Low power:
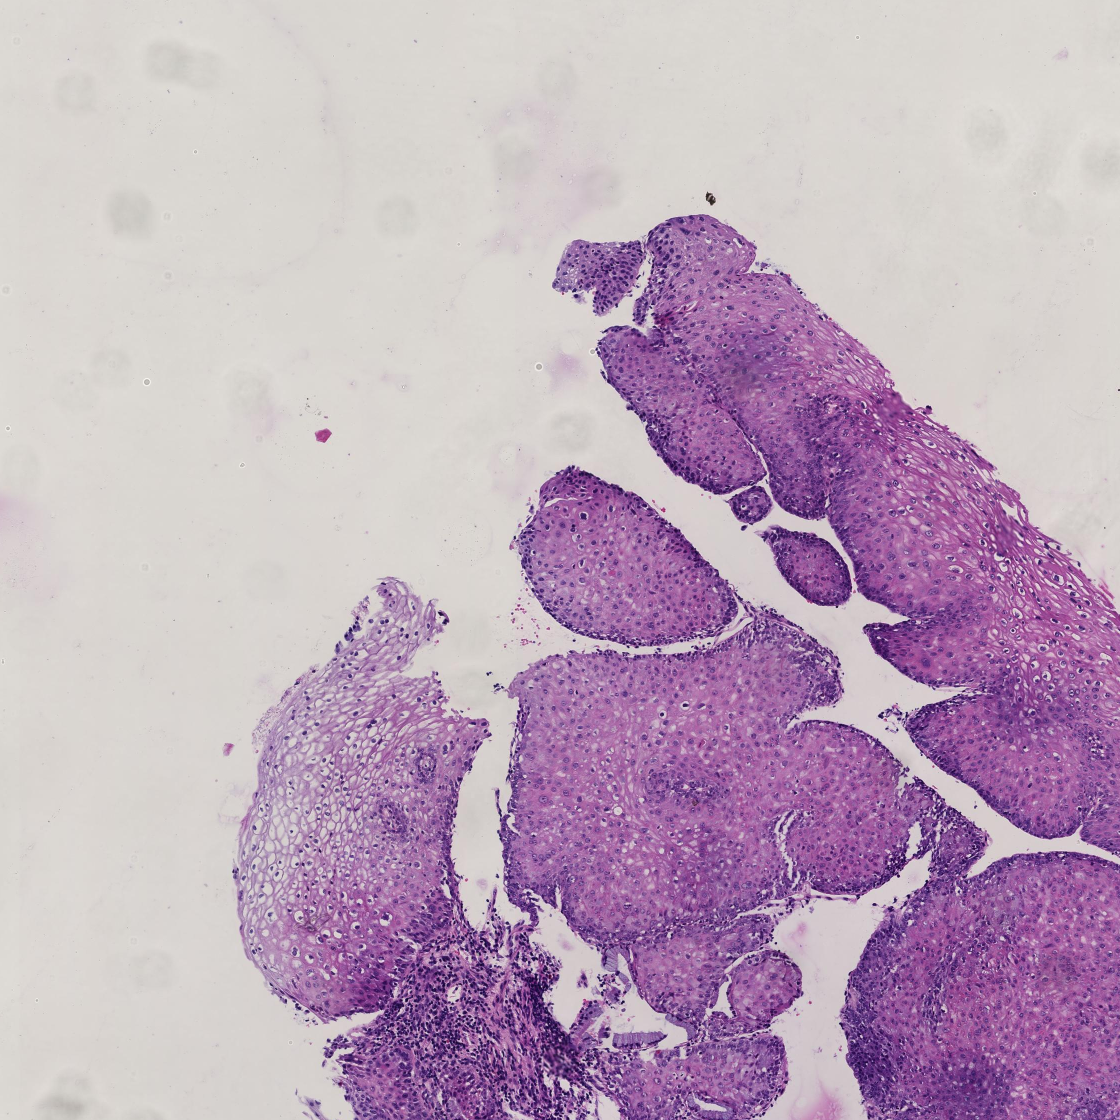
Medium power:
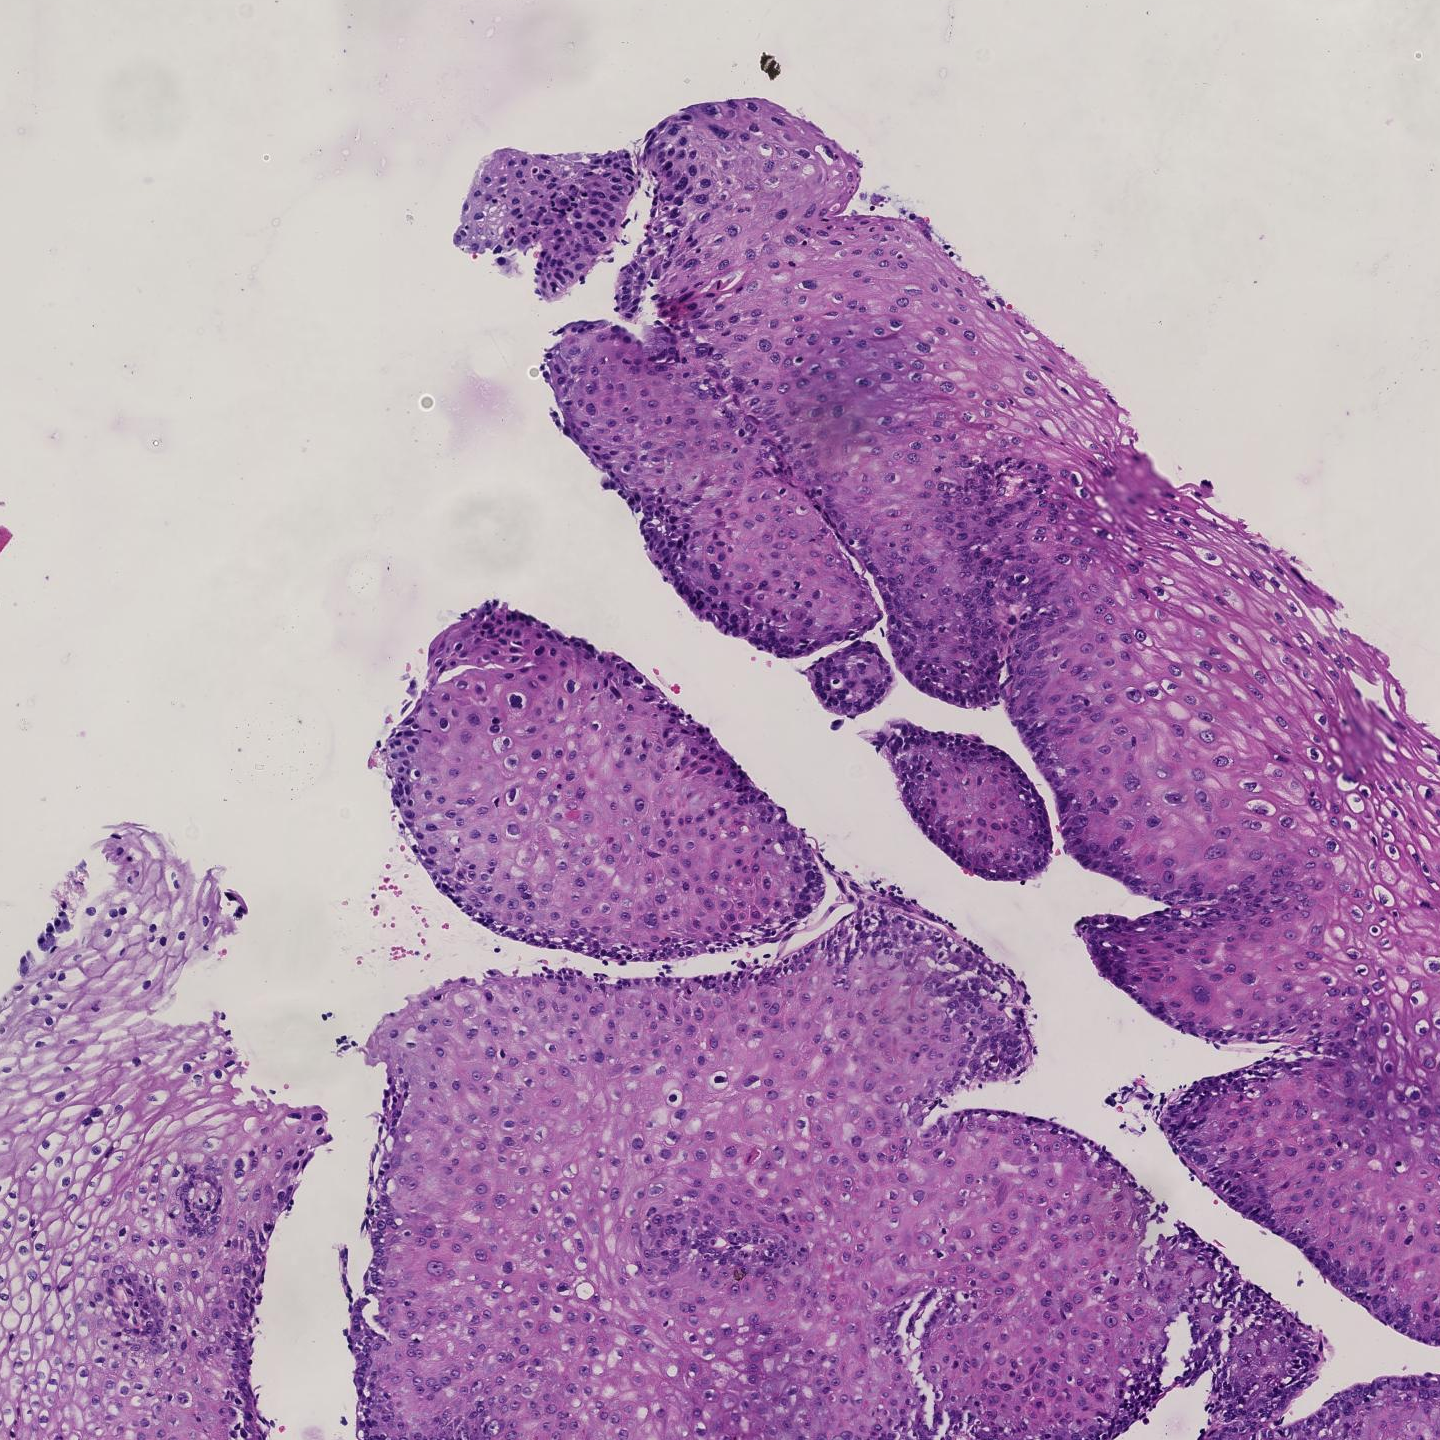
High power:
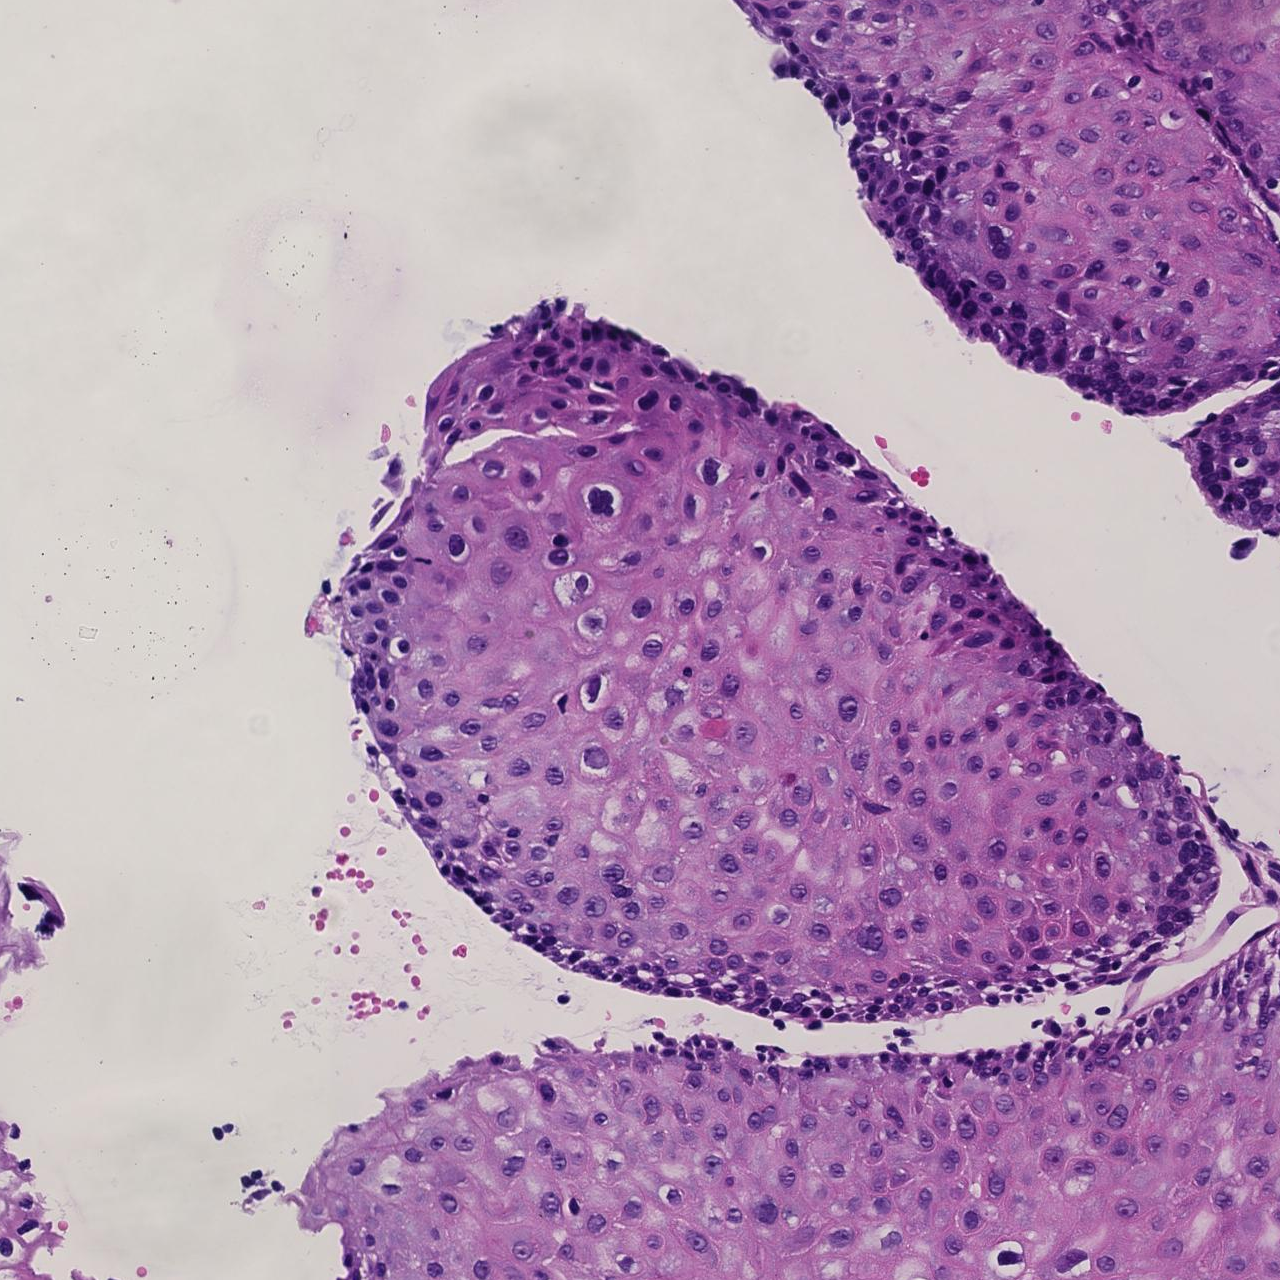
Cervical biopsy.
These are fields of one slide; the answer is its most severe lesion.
Low-grade squamous intraepithelial lesion.